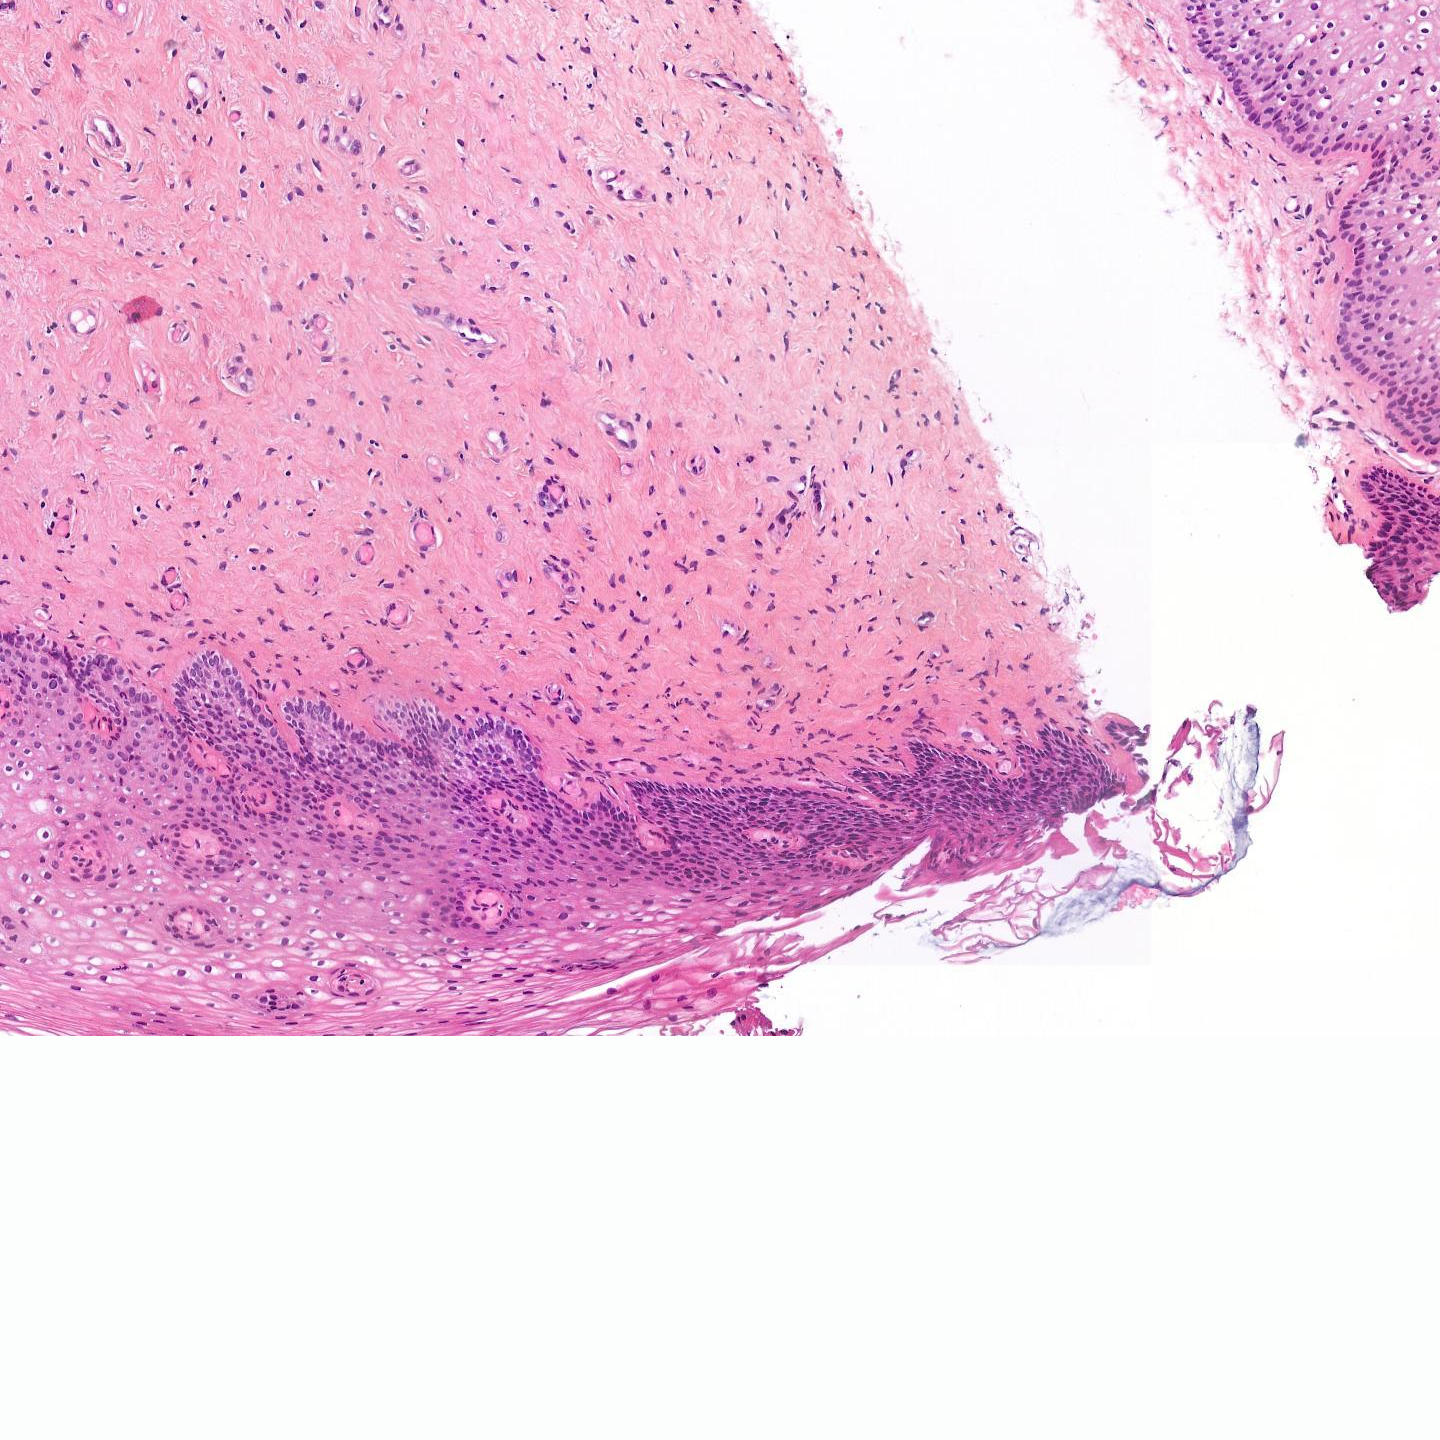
Cervical biopsy.
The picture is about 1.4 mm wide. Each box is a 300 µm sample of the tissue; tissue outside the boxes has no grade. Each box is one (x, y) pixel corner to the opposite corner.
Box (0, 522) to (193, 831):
Benign (normal or subnormal).
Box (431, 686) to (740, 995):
Benign (normal or subnormal).
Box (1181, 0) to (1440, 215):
Benign (normal or subnormal).